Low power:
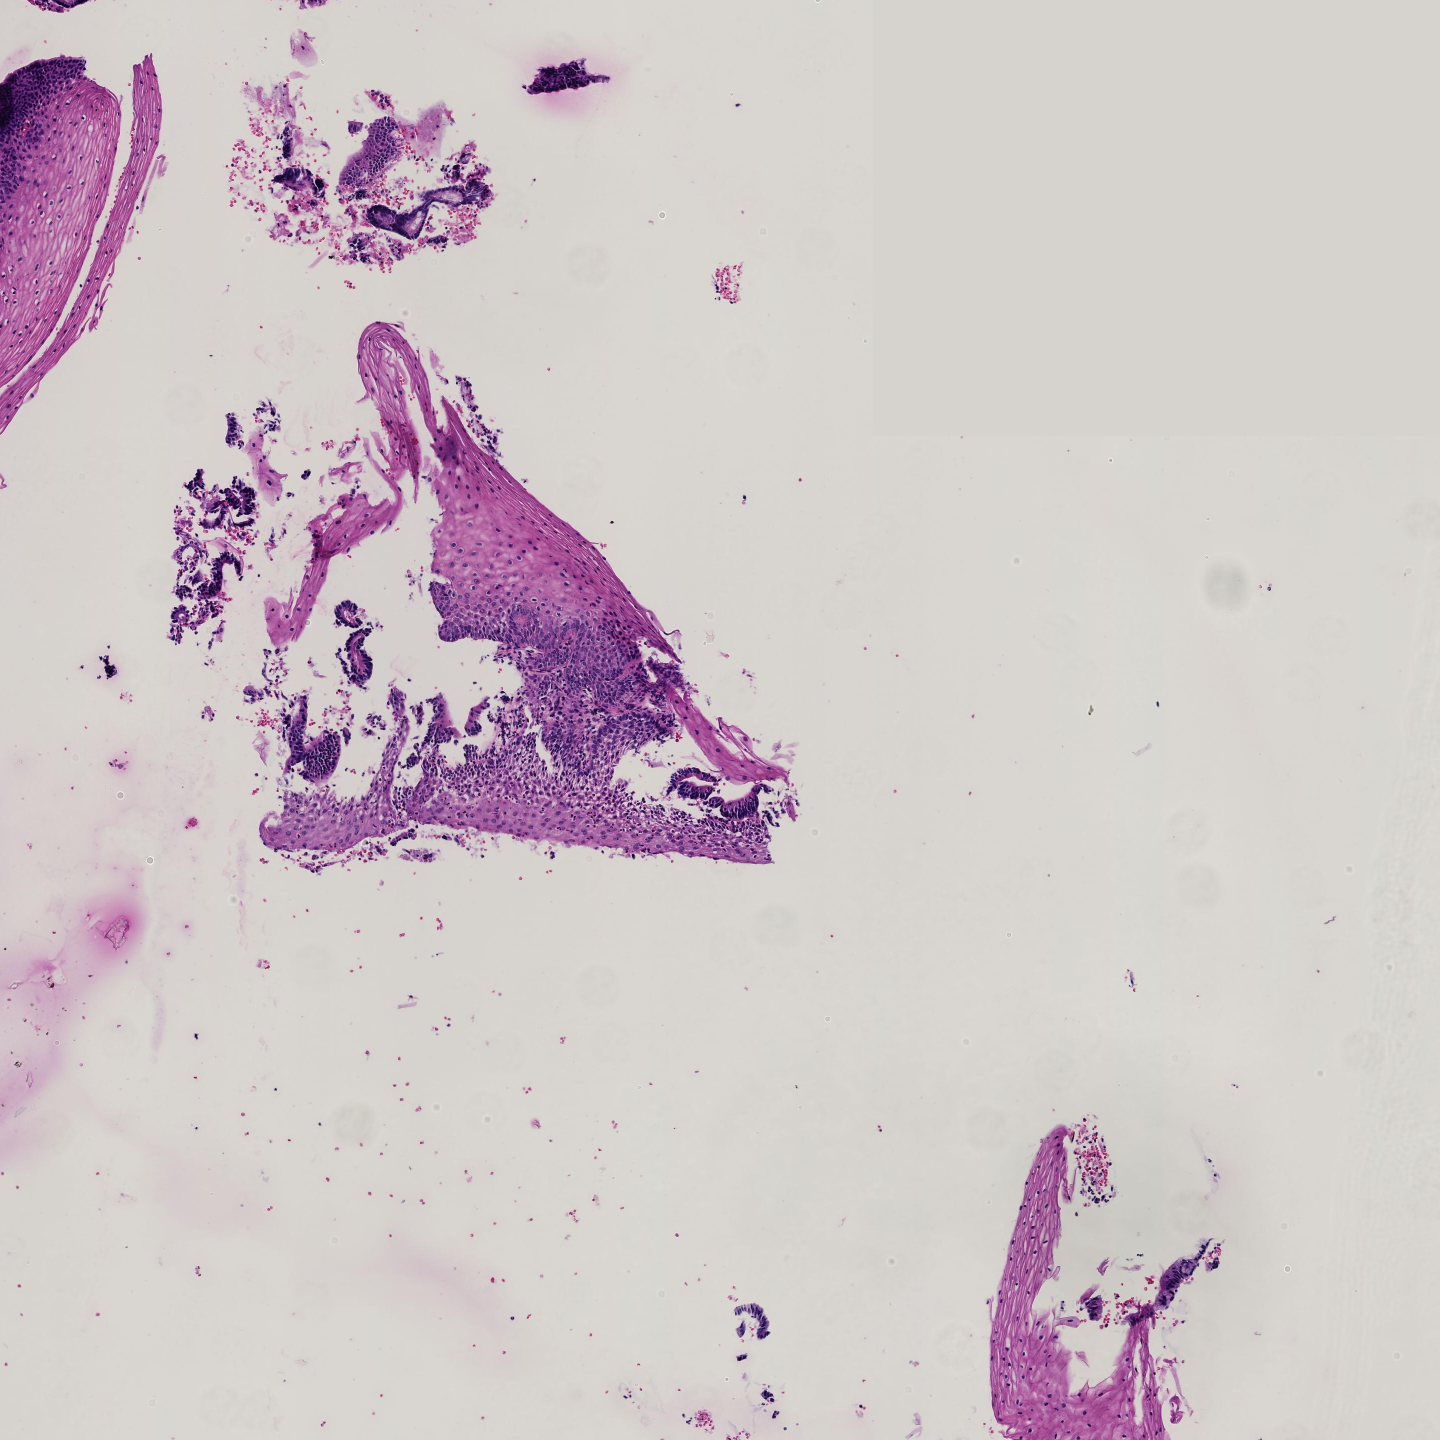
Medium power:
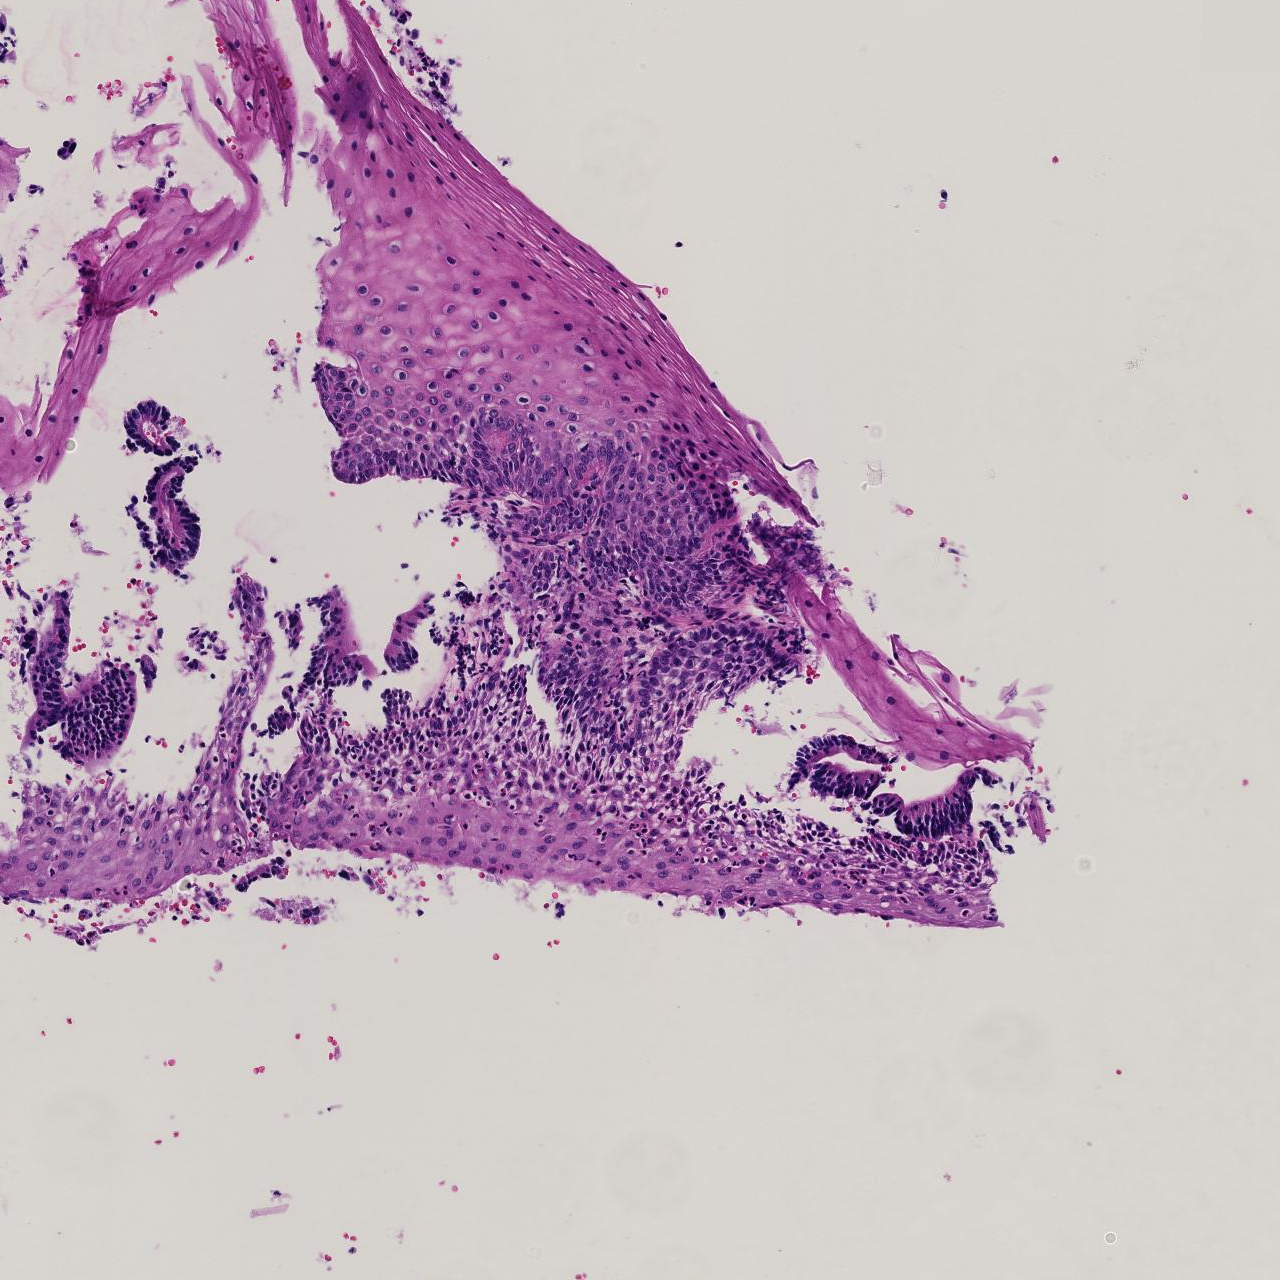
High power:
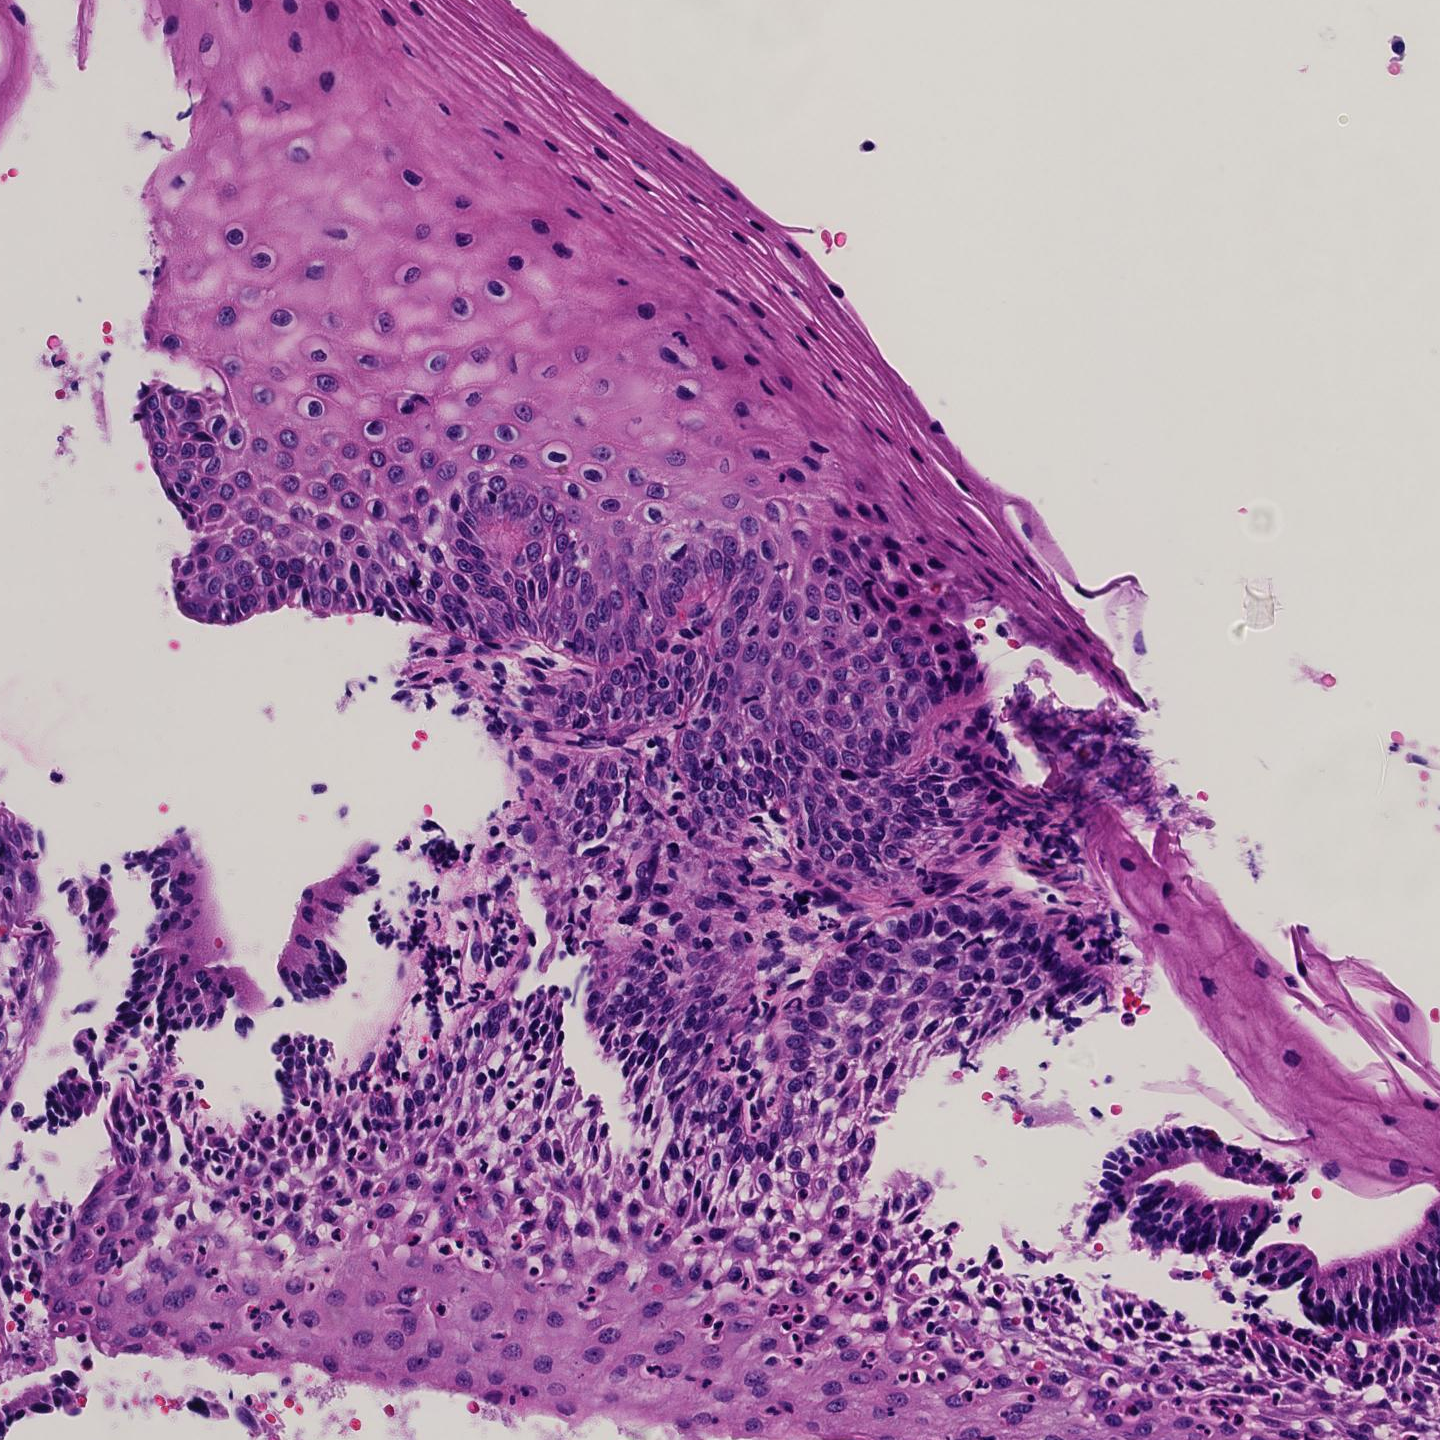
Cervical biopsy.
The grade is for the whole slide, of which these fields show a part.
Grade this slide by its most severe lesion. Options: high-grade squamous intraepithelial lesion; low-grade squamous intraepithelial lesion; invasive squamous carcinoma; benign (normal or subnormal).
High-grade squamous intraepithelial lesion.